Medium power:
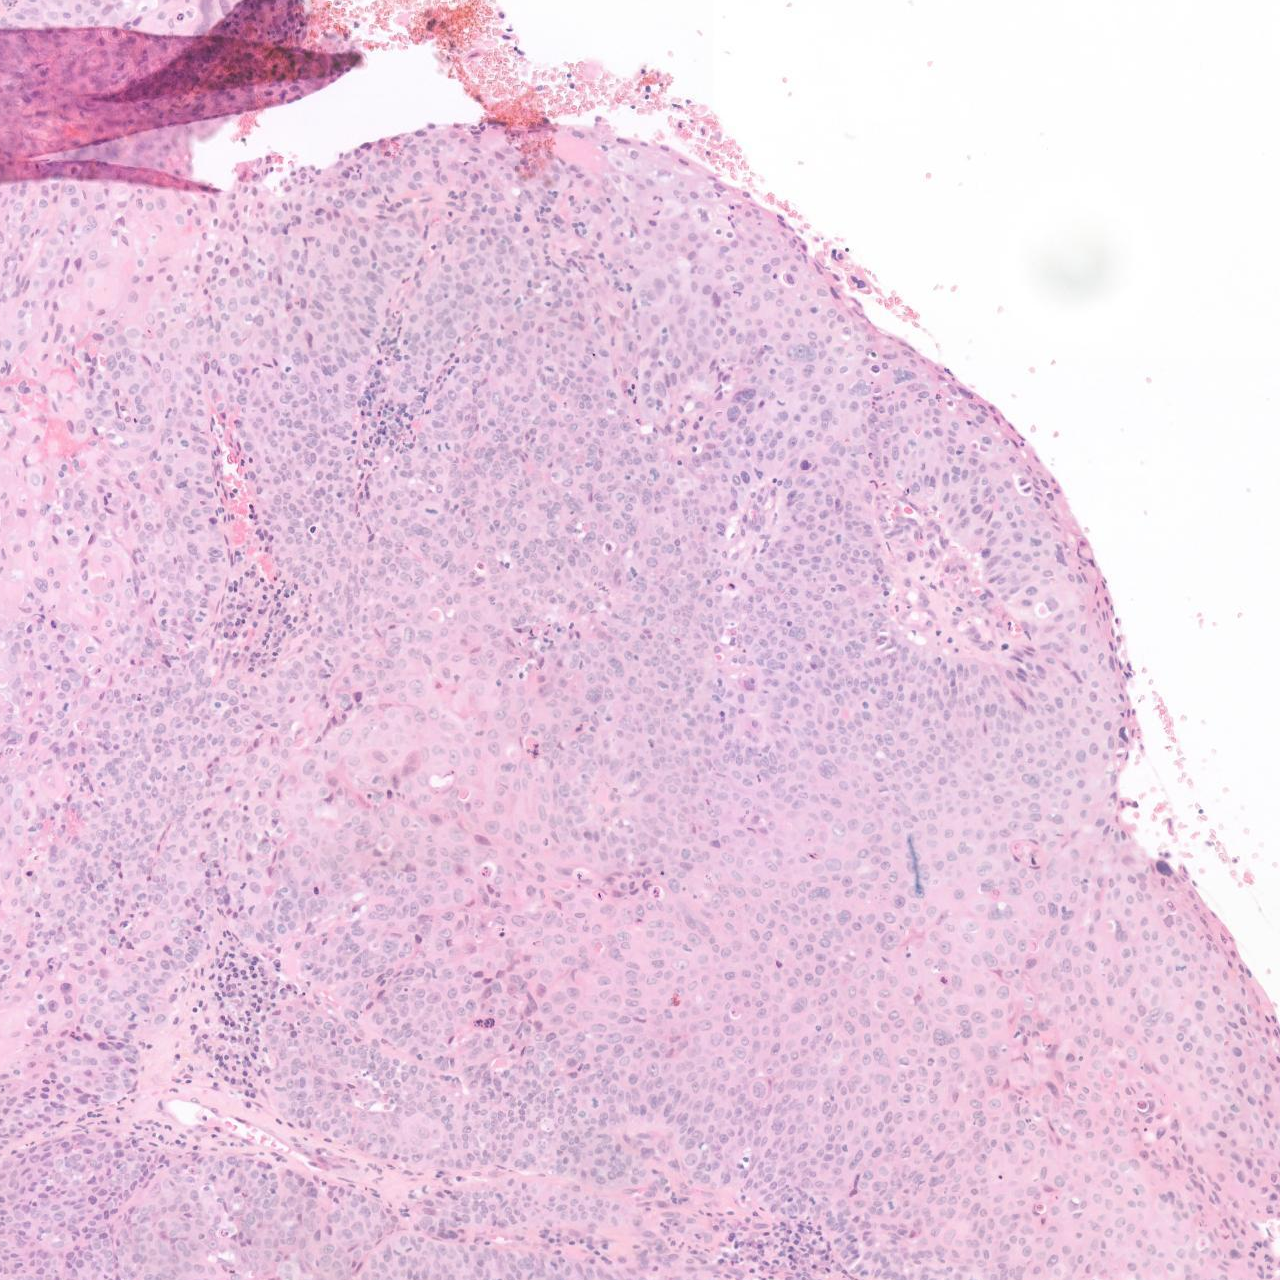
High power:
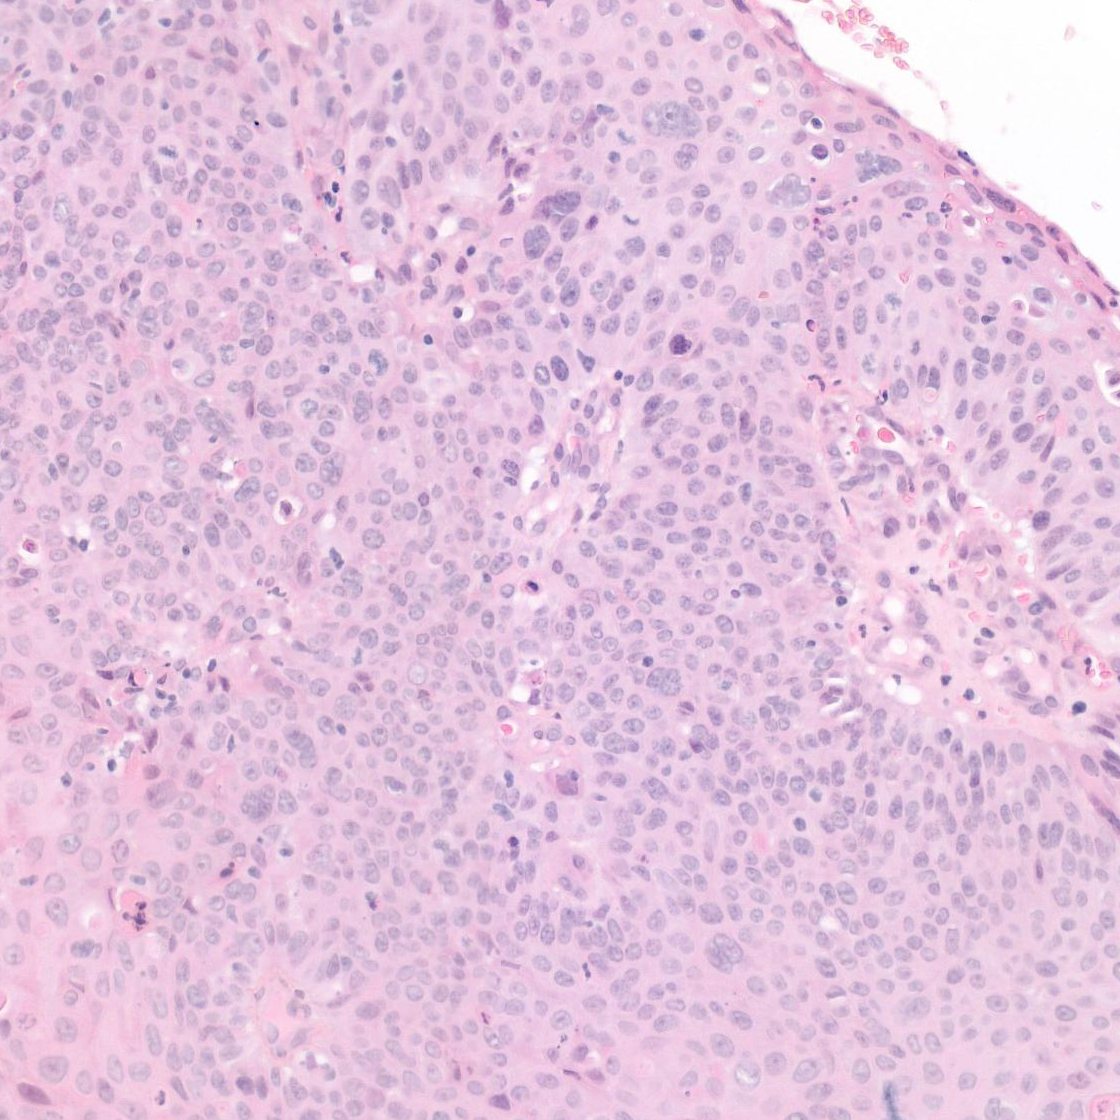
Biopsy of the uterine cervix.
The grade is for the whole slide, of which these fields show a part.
Invasive cancer (squamous carcinoma).